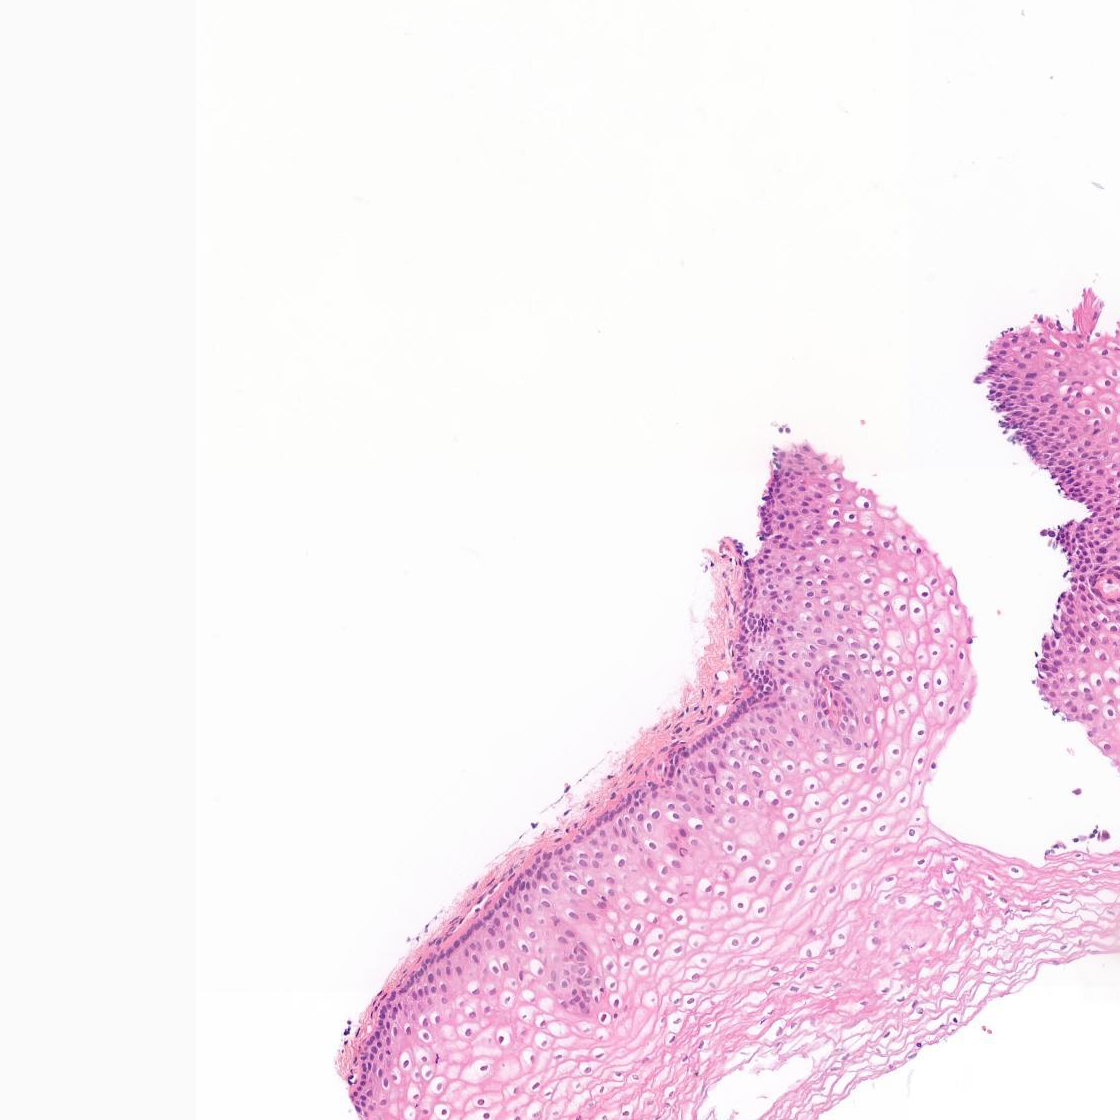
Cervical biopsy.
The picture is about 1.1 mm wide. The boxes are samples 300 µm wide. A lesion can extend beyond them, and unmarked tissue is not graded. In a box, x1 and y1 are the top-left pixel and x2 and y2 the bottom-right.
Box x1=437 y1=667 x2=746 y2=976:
Benign.